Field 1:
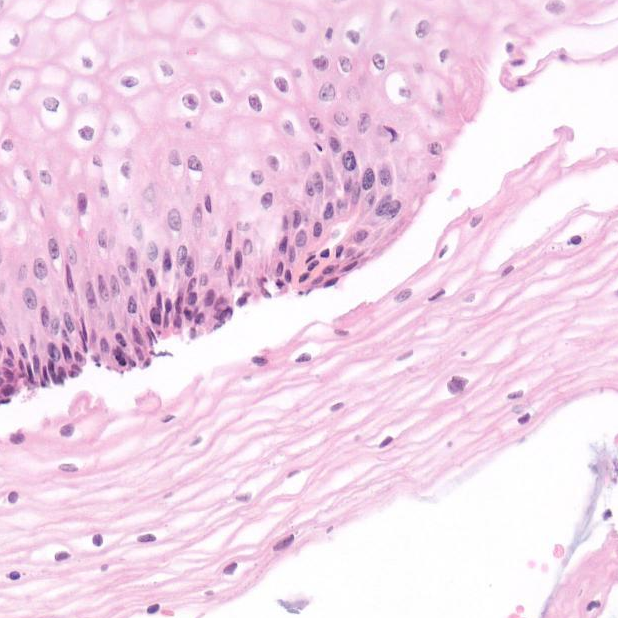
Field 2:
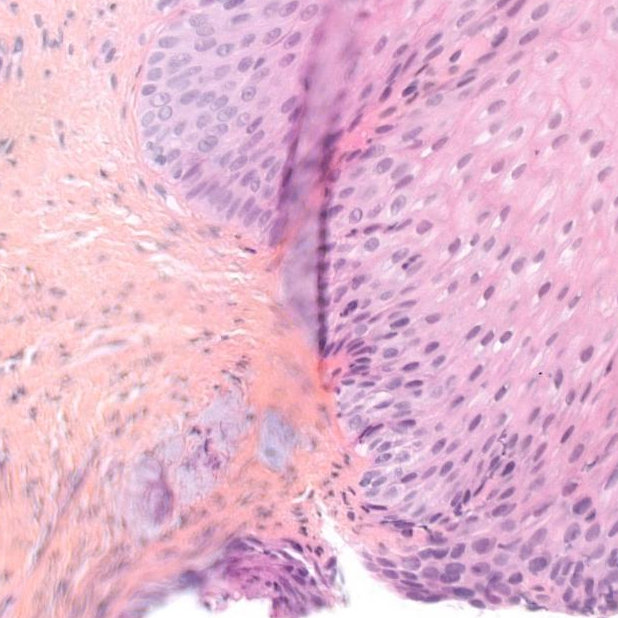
Biopsy of the uterine cervix.
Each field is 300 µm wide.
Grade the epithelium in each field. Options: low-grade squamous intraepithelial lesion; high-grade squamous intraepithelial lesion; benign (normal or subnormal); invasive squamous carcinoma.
Field 1: benign (normal or subnormal).
Field 2: benign (normal or subnormal).